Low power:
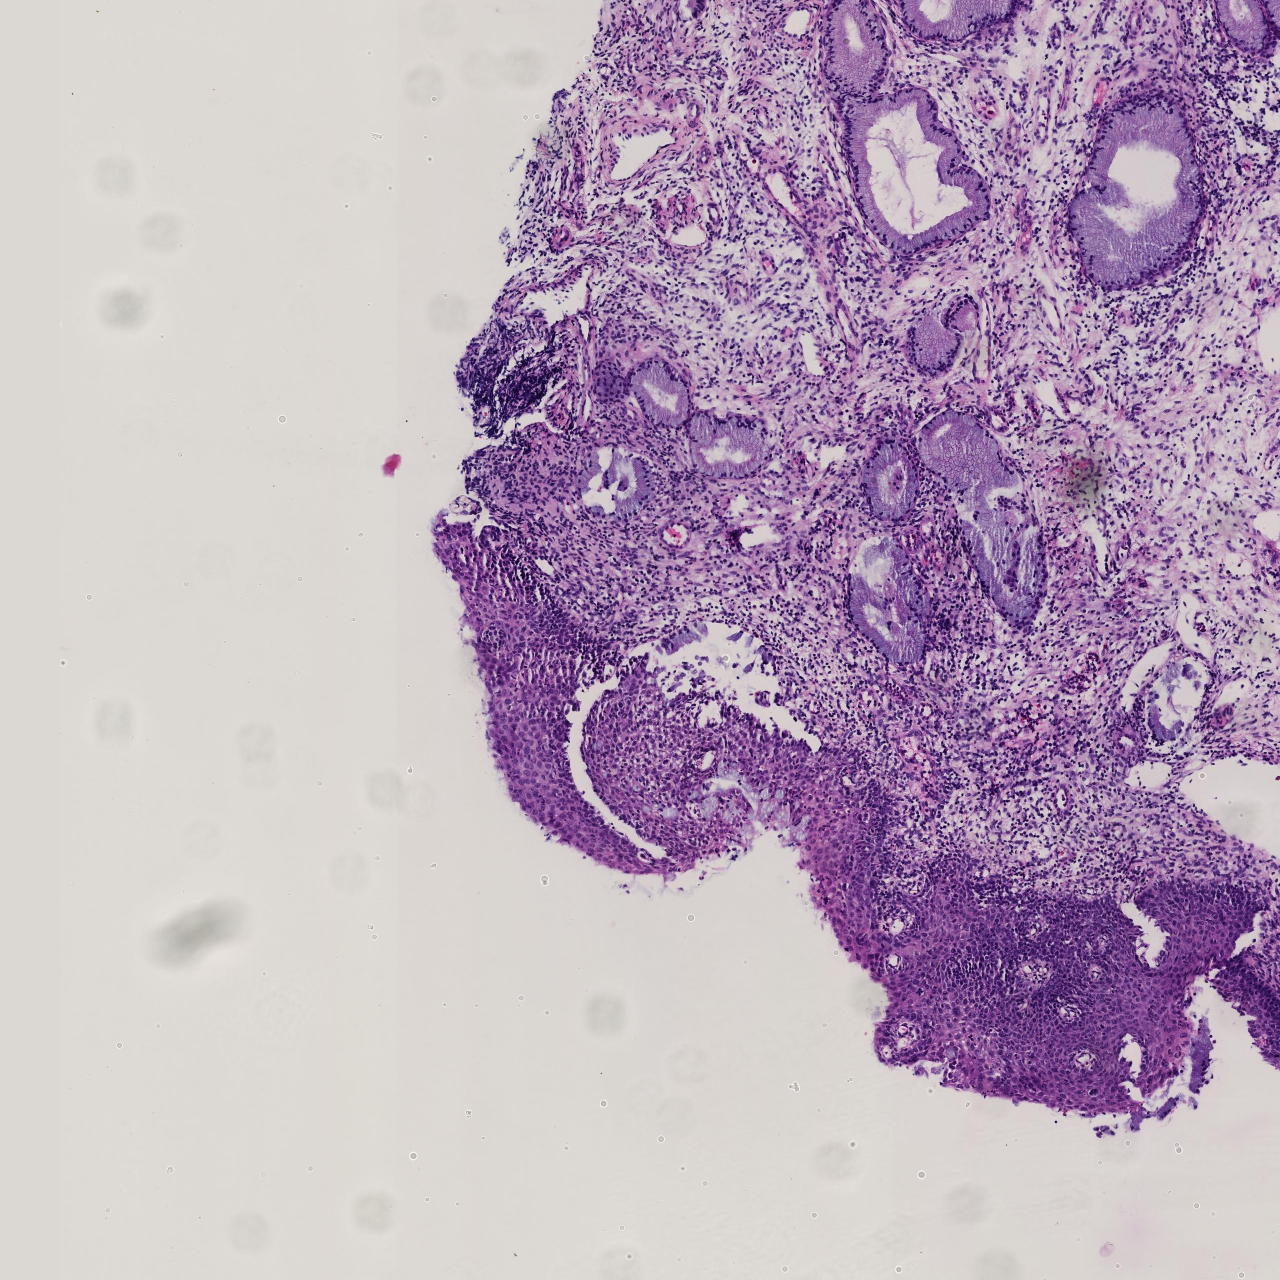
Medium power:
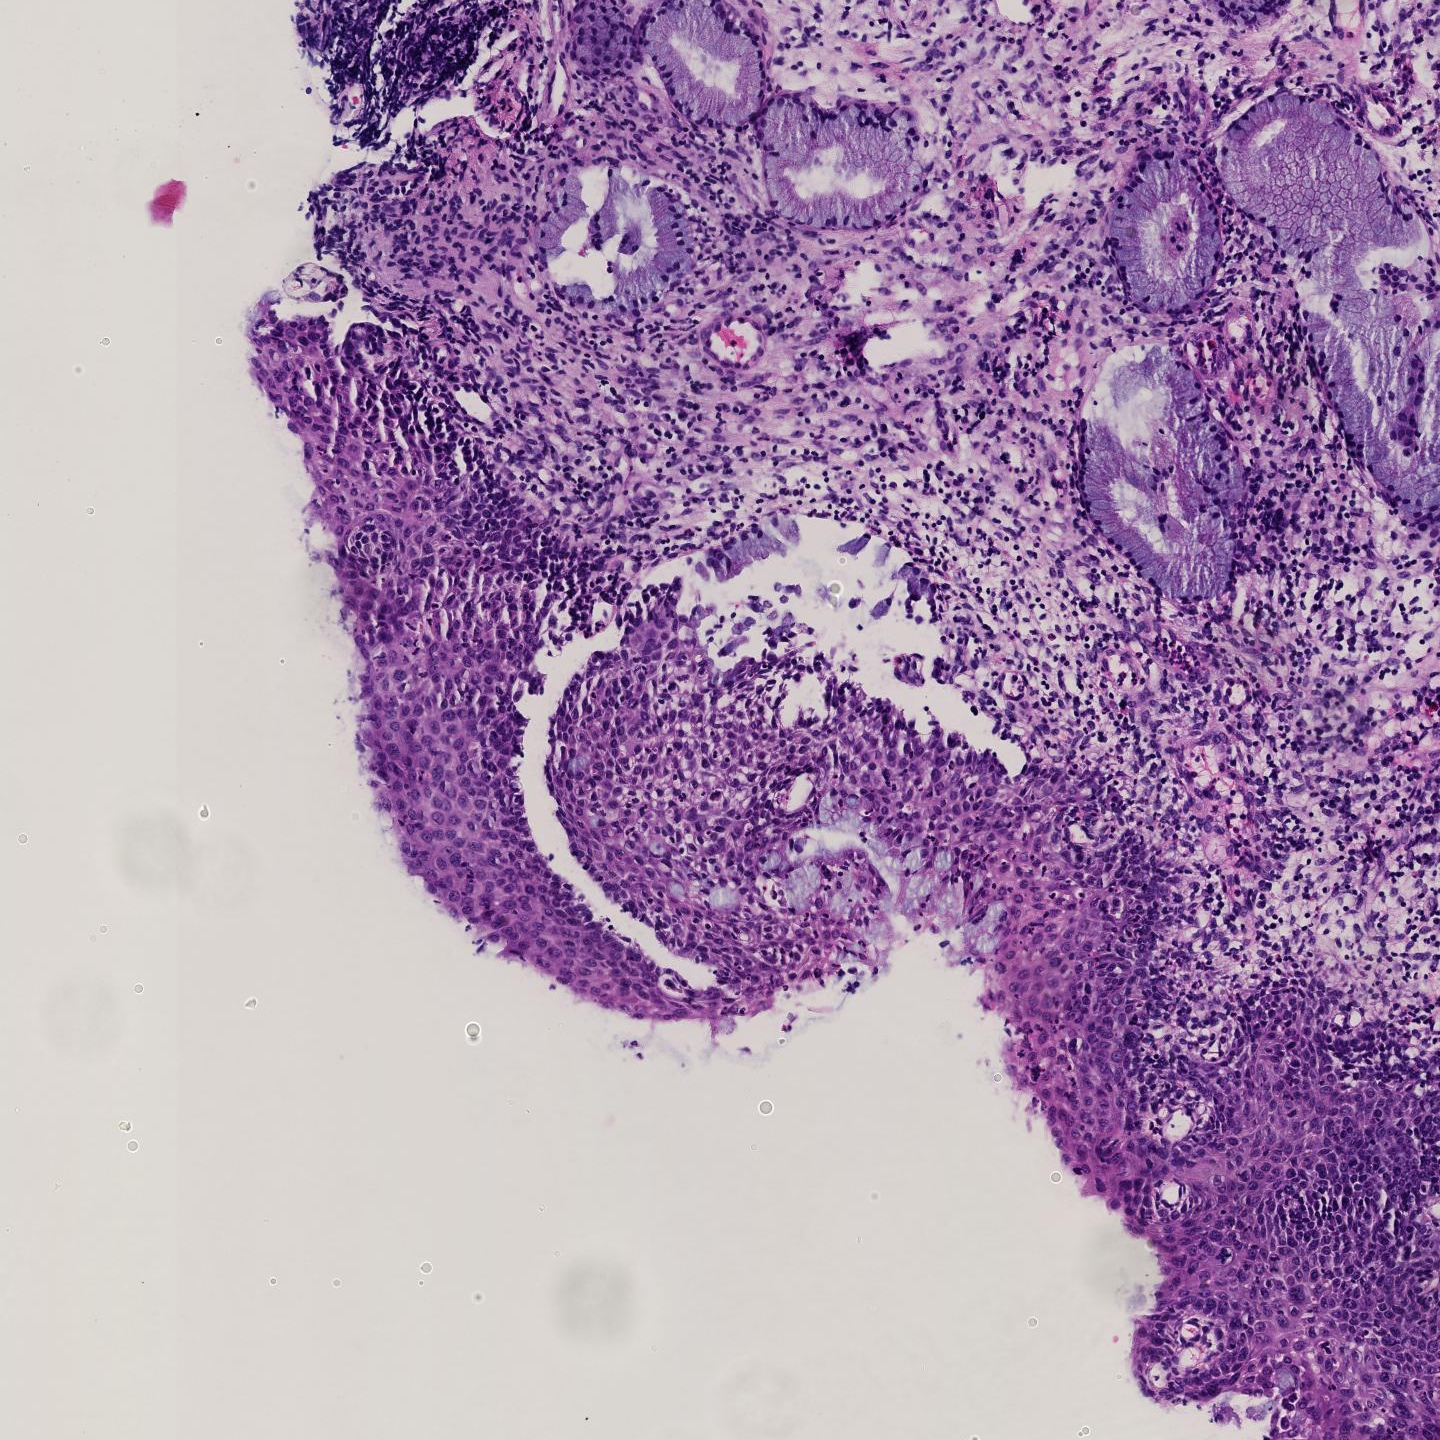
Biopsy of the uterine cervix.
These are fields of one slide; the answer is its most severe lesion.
HSIL (high-grade squamous intraepithelial lesion).